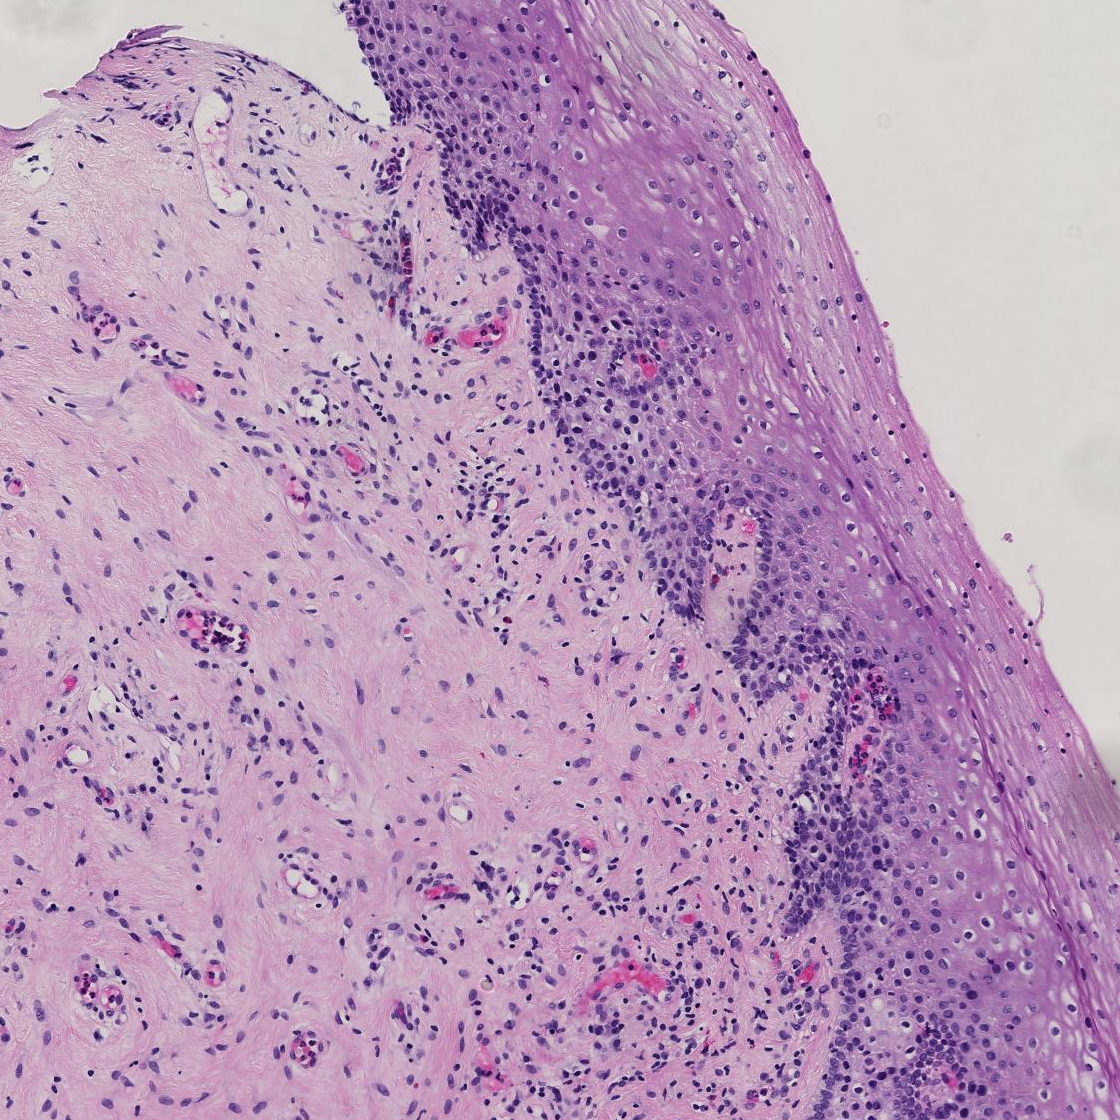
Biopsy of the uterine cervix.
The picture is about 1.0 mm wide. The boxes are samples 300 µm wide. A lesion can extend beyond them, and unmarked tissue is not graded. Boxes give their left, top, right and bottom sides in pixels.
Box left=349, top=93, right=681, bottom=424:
Benign.
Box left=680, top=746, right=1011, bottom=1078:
Benign.